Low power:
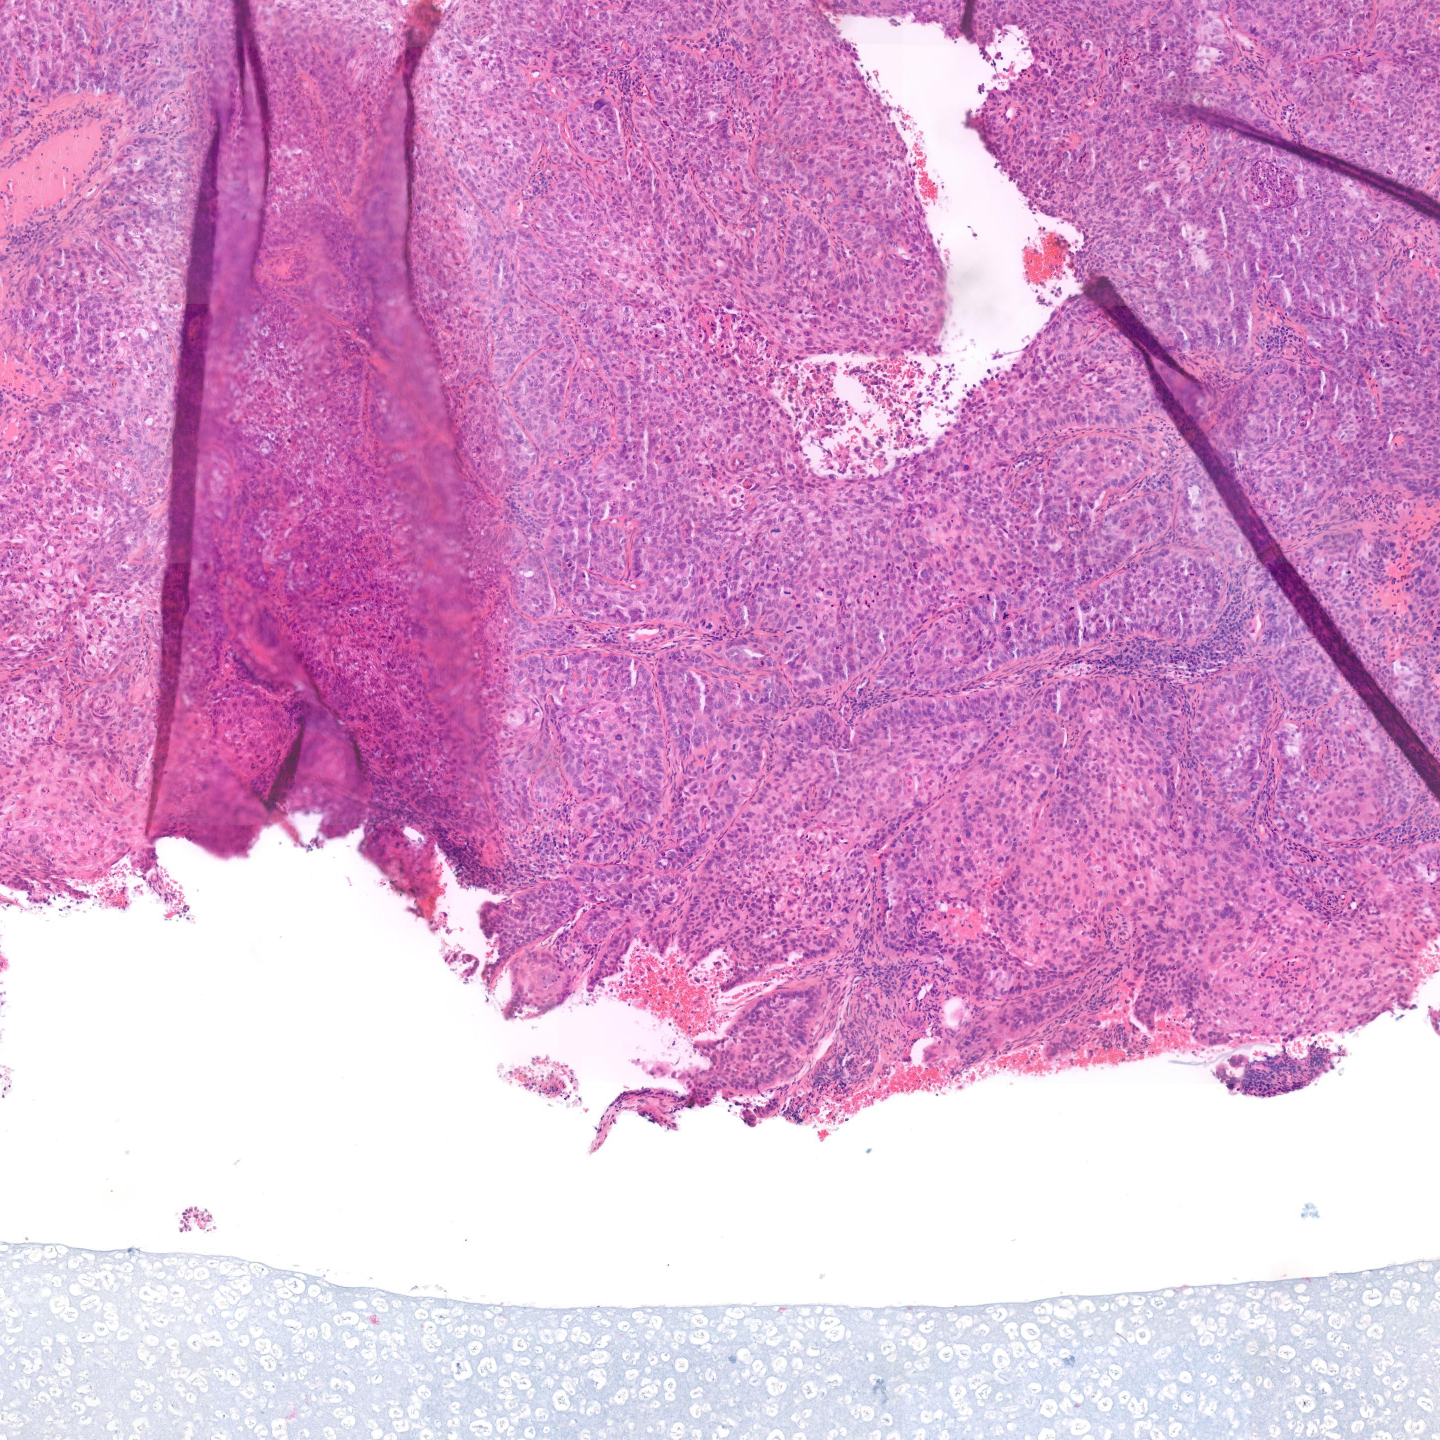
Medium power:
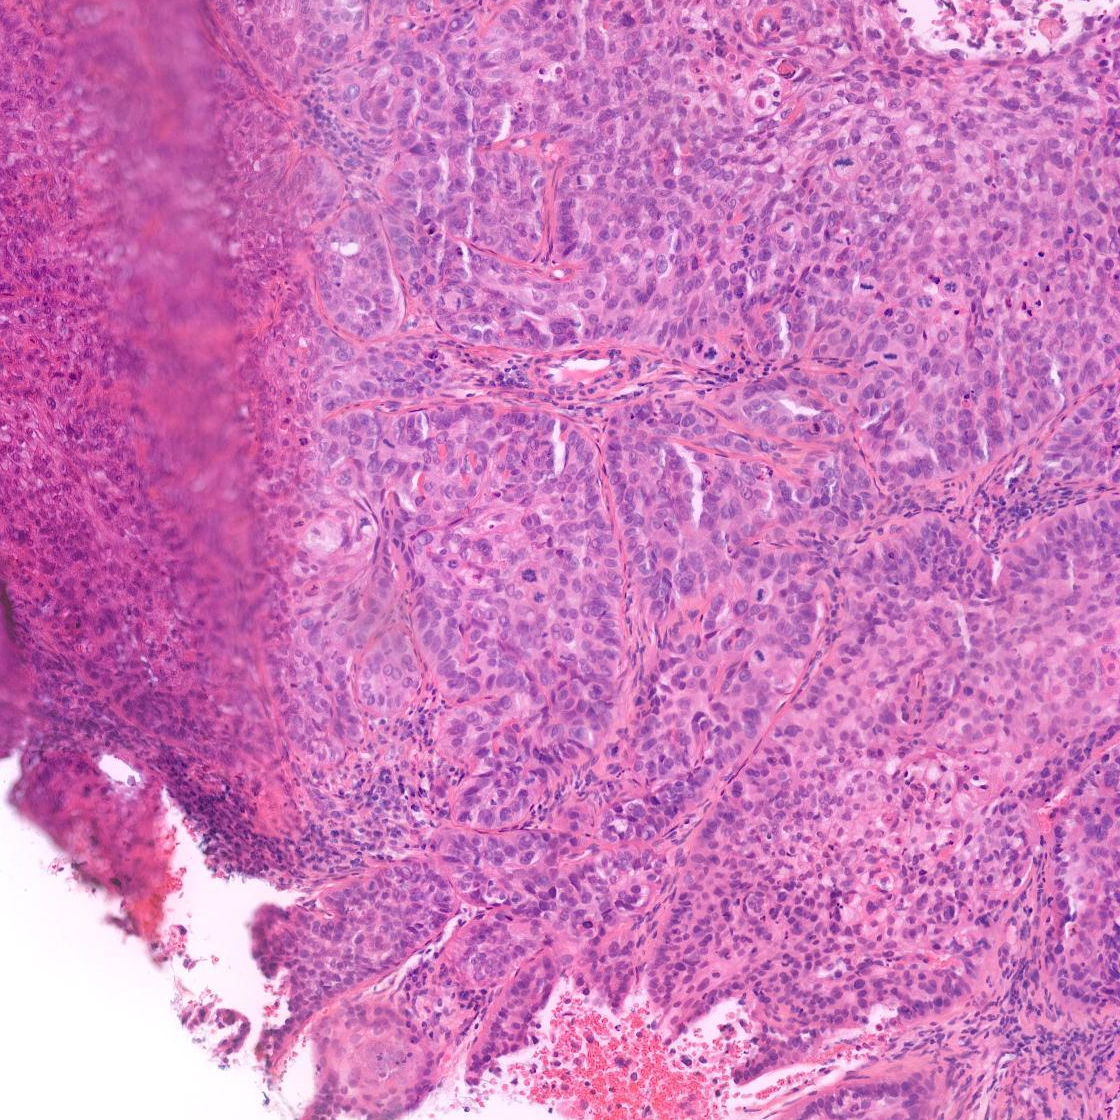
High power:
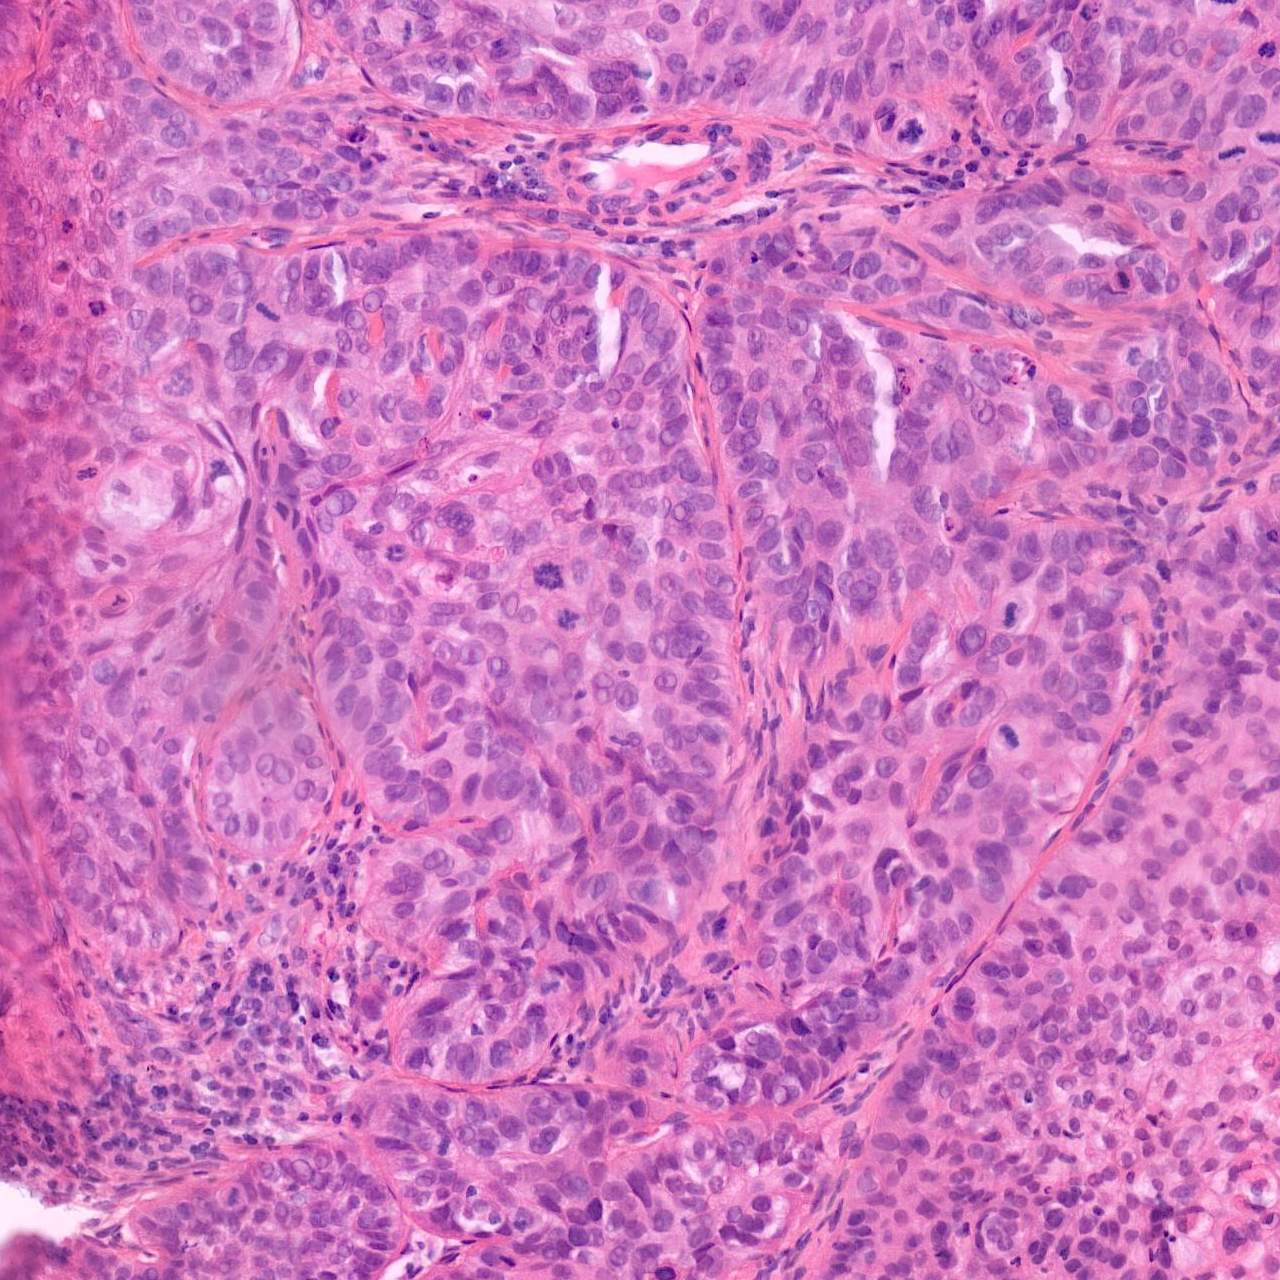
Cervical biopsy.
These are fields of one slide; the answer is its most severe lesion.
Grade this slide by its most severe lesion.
Slide grade: invasive cancer (squamous carcinoma).